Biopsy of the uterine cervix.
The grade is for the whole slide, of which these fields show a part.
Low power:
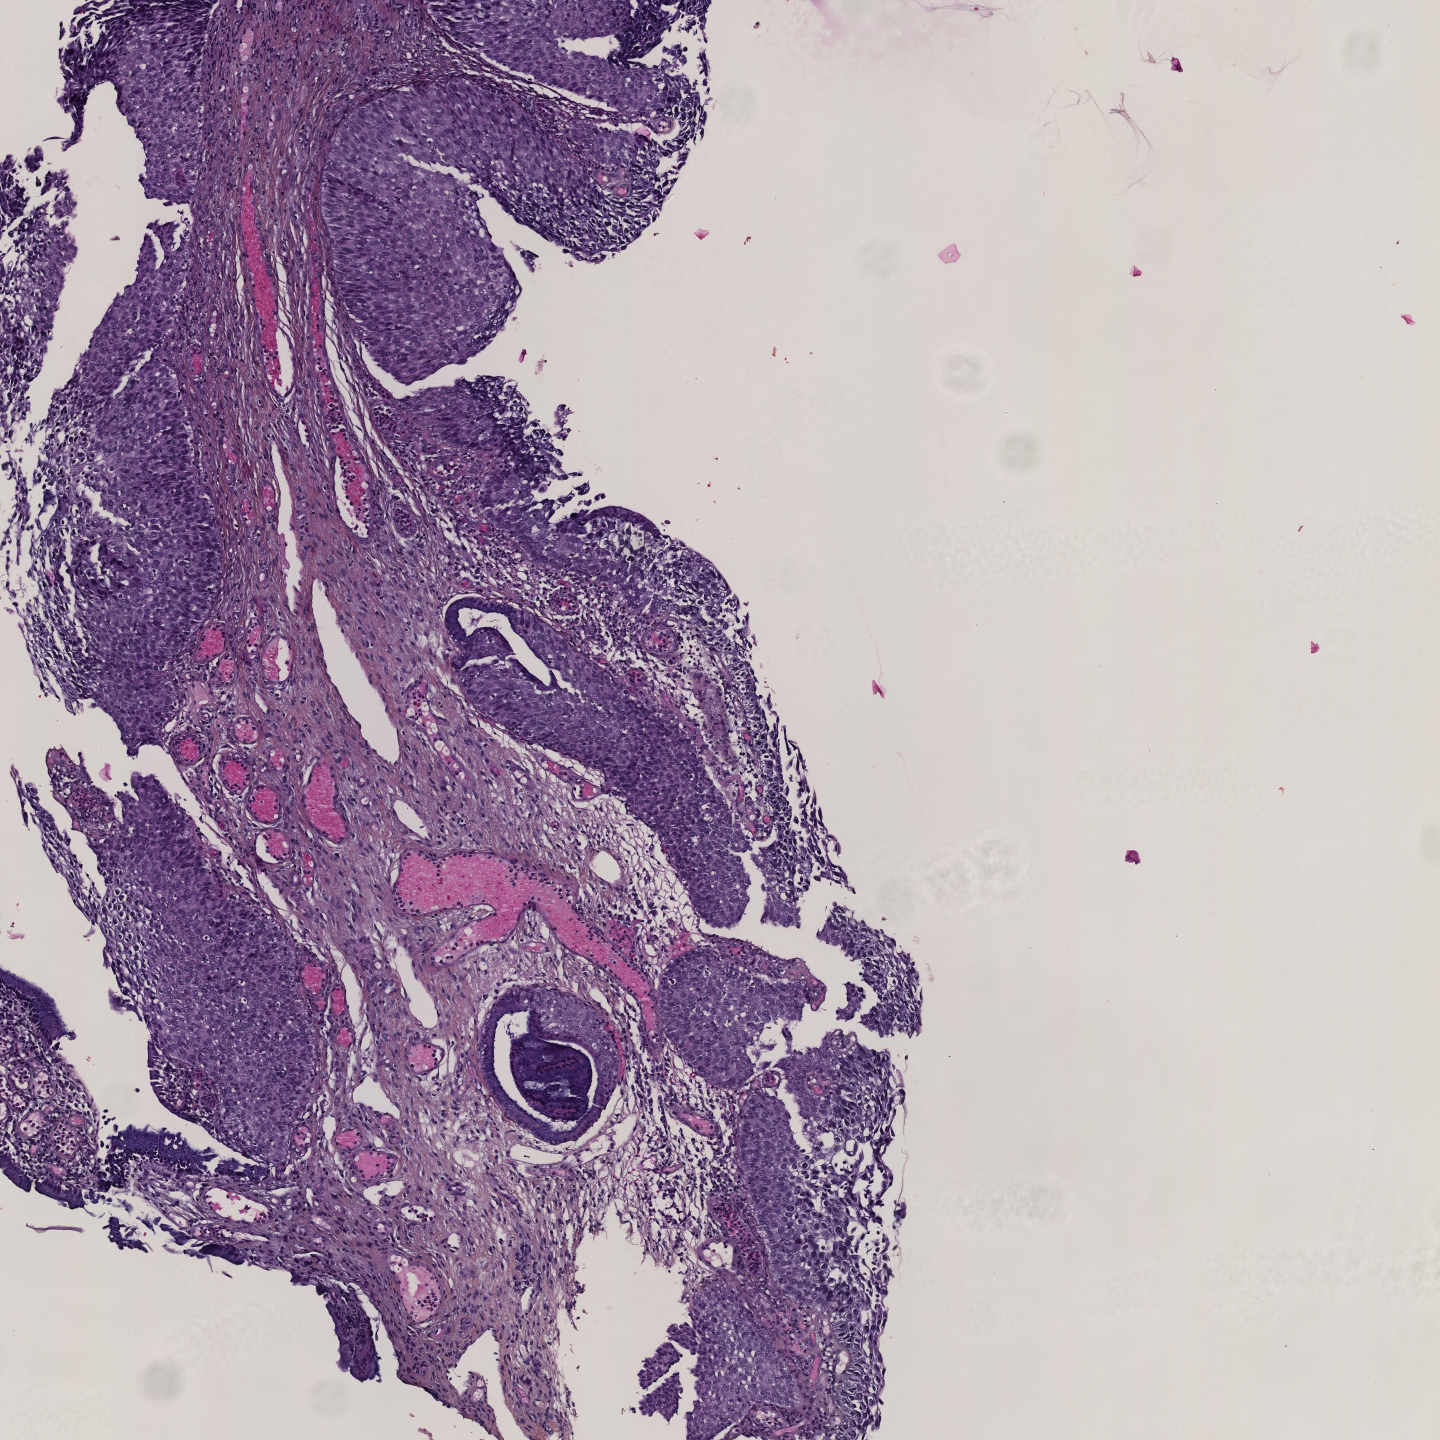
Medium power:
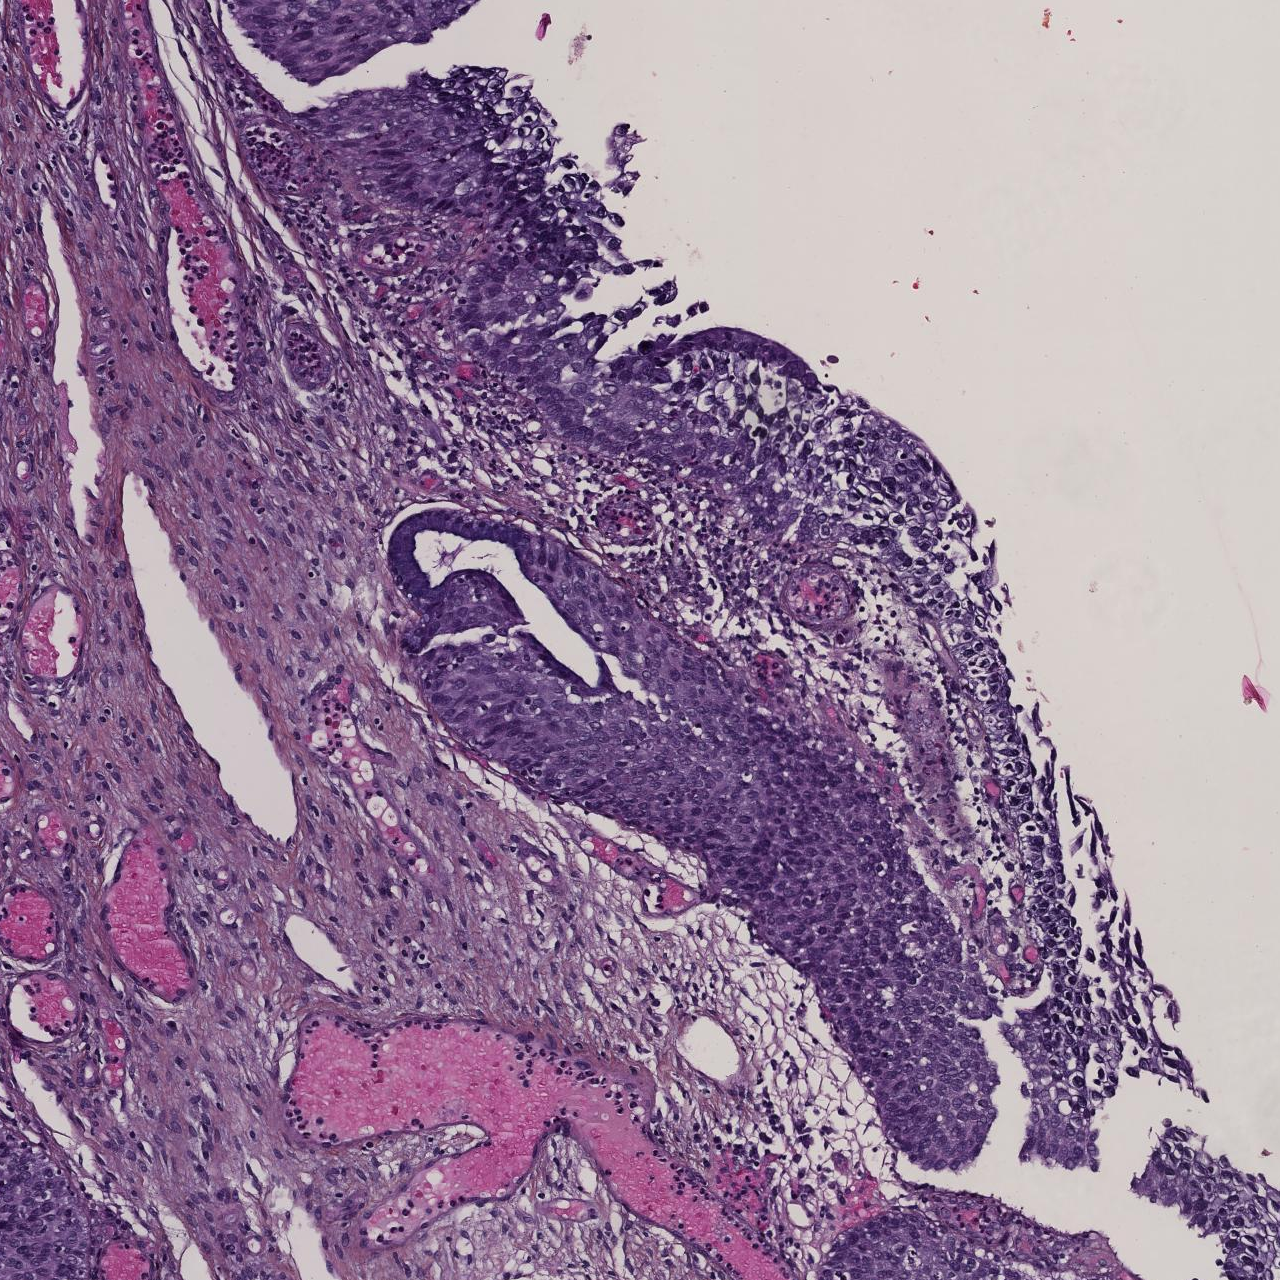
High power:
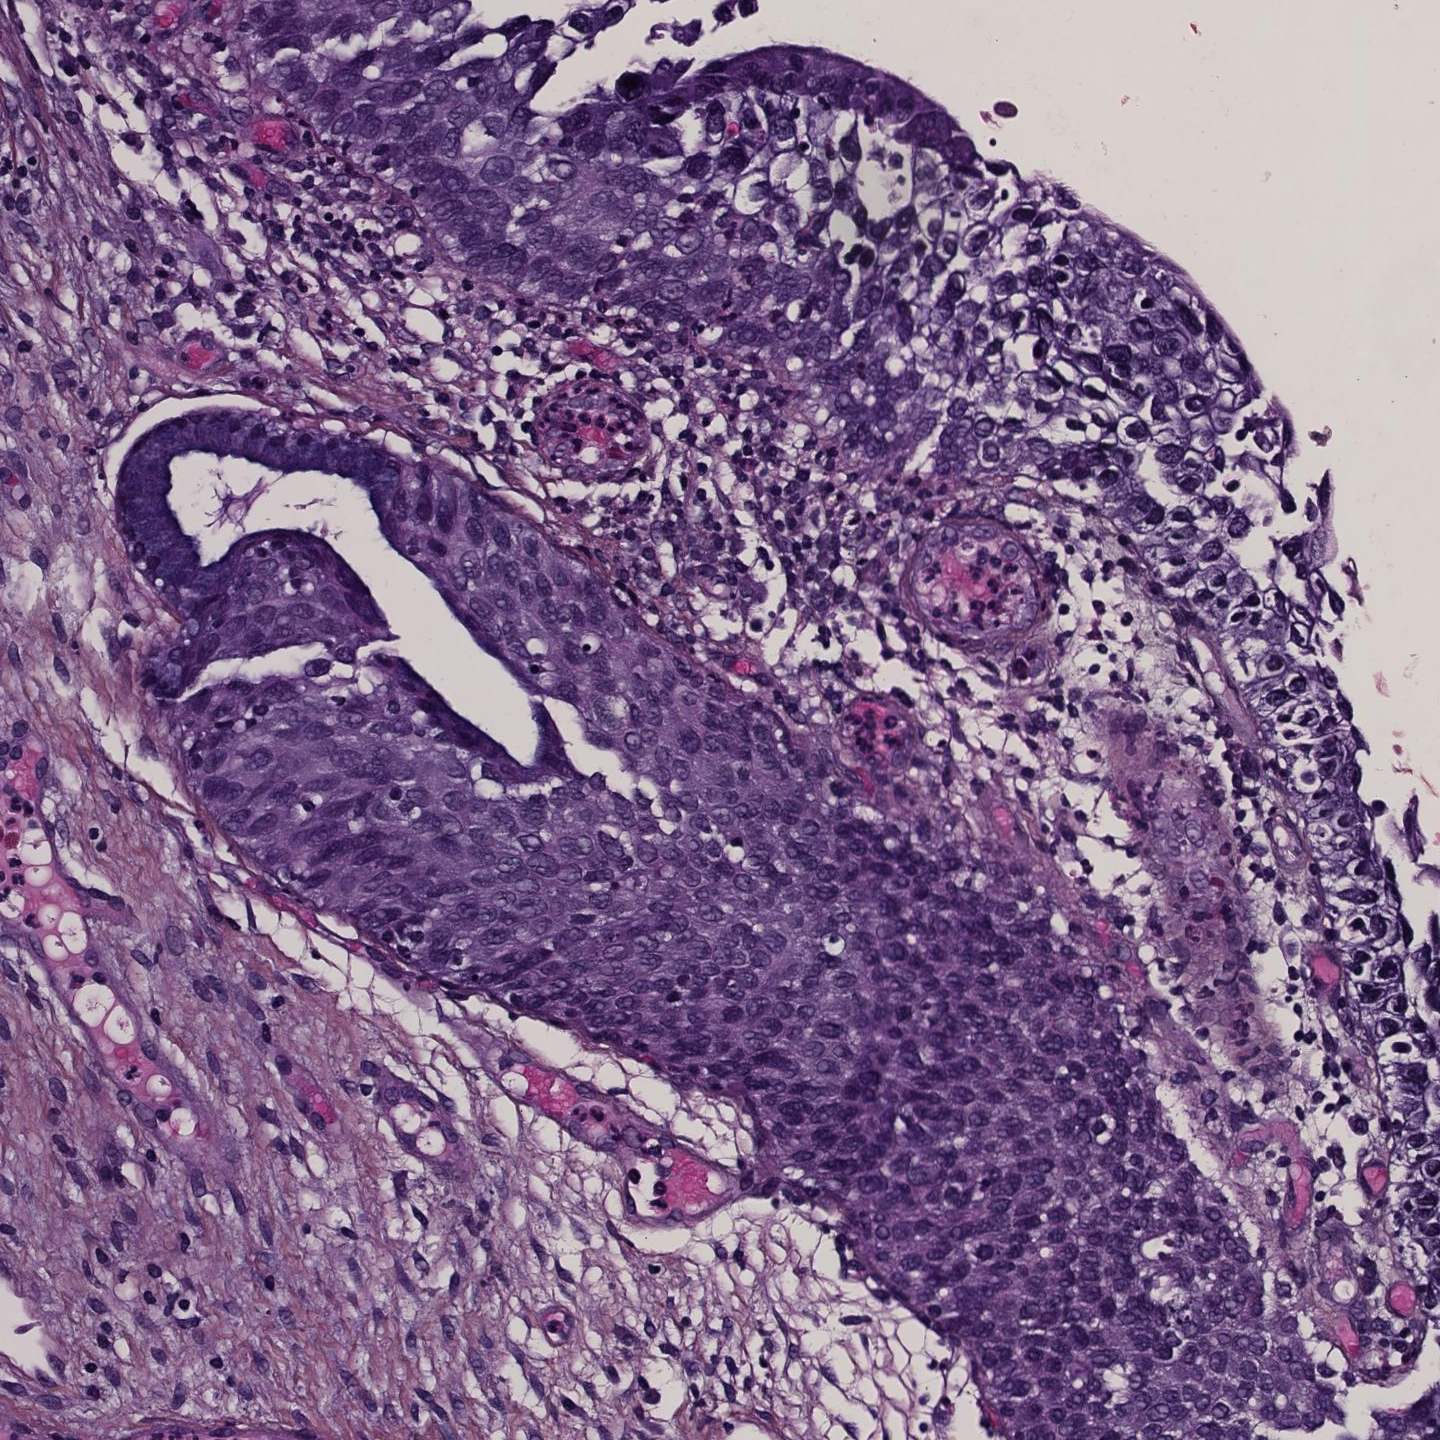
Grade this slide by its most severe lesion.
Slide grade: HSIL (high-grade squamous intraepithelial lesion).